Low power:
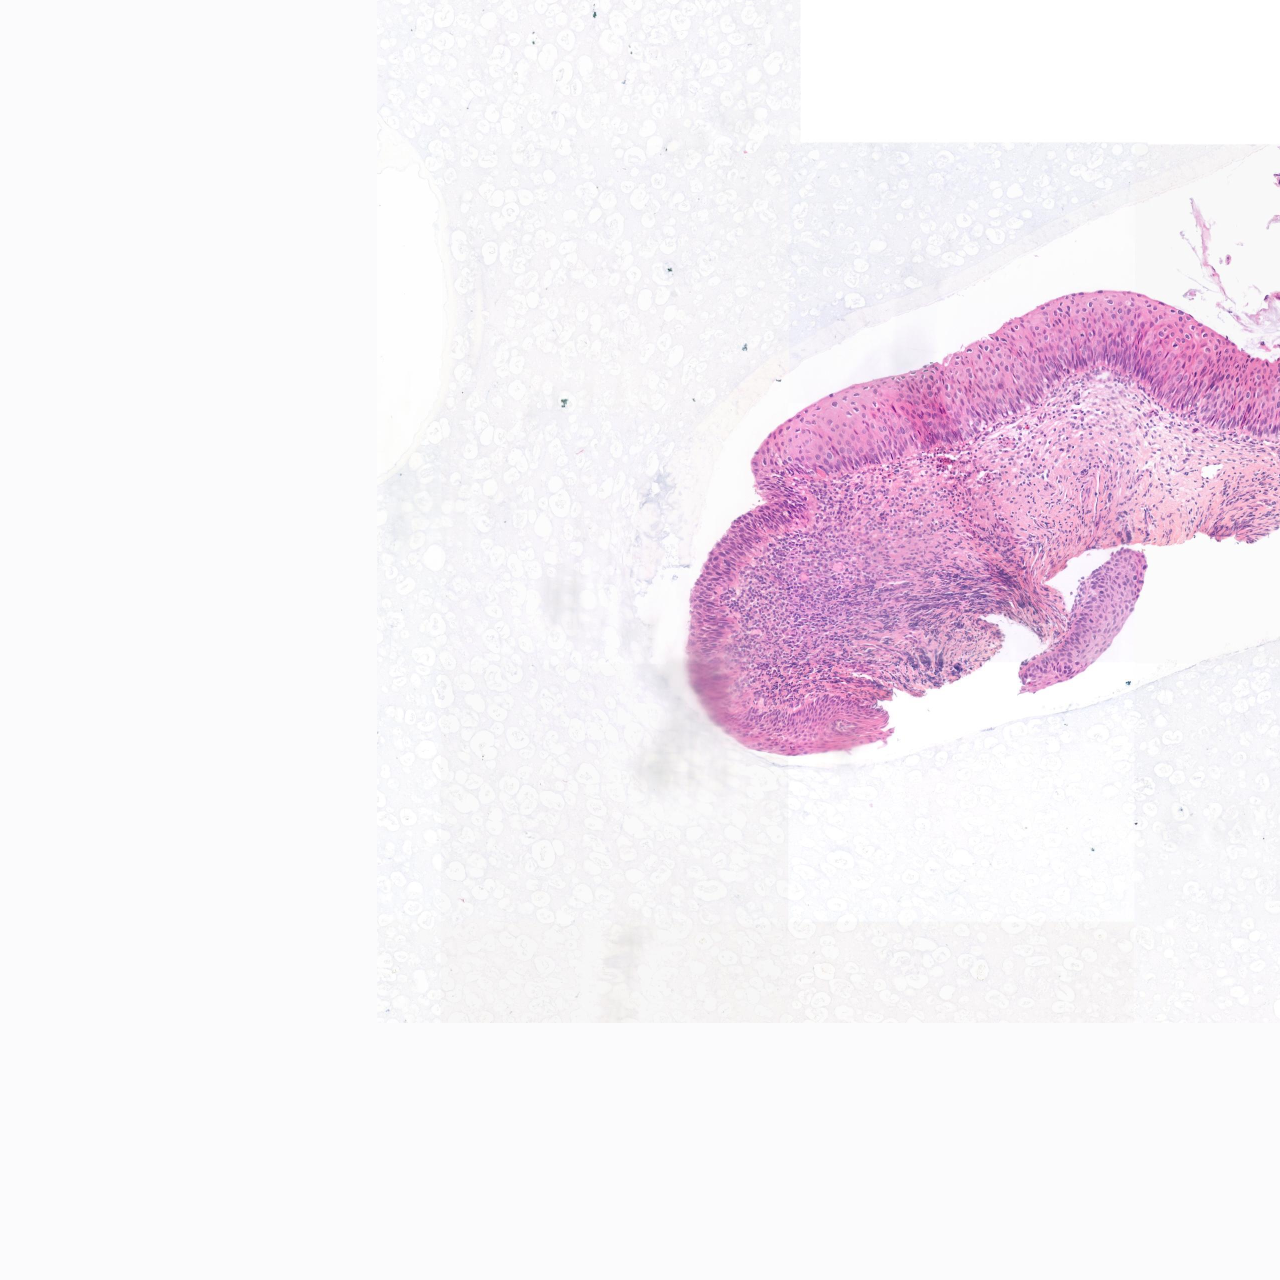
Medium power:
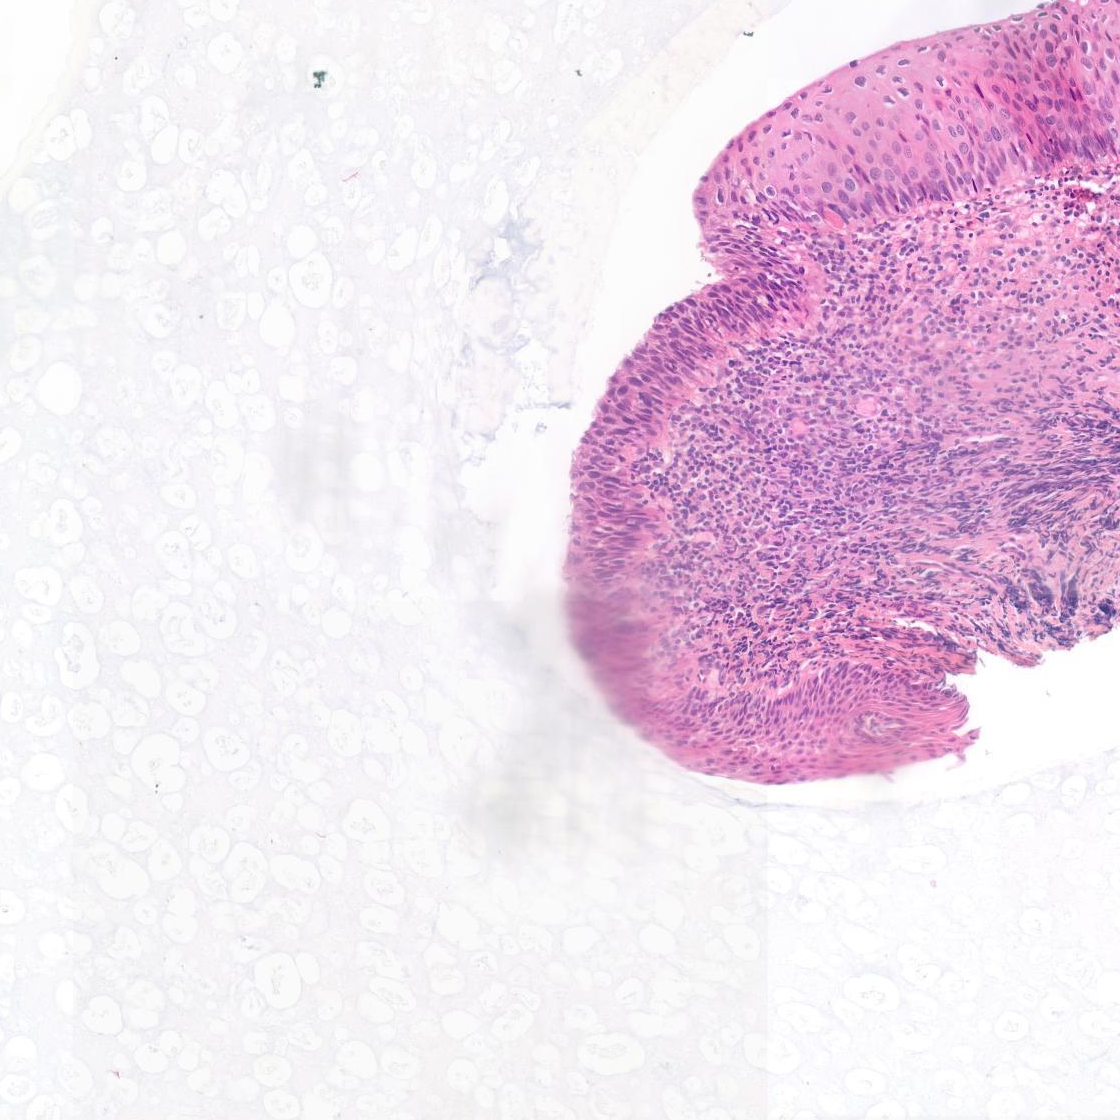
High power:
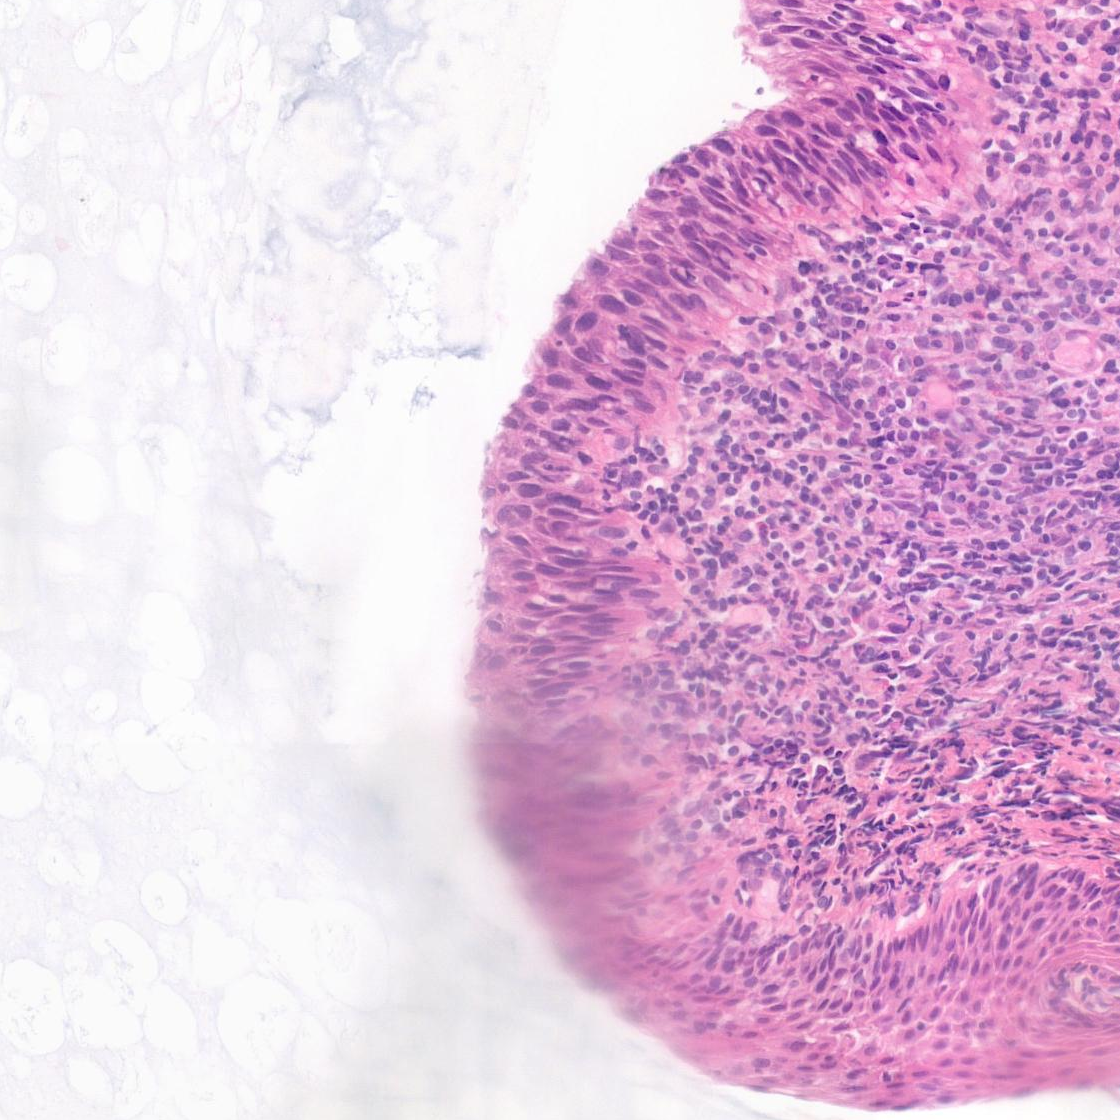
Biopsy of the uterine cervix.
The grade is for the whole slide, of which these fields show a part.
Most severe finding on the slide: high-grade squamous intraepithelial lesion.